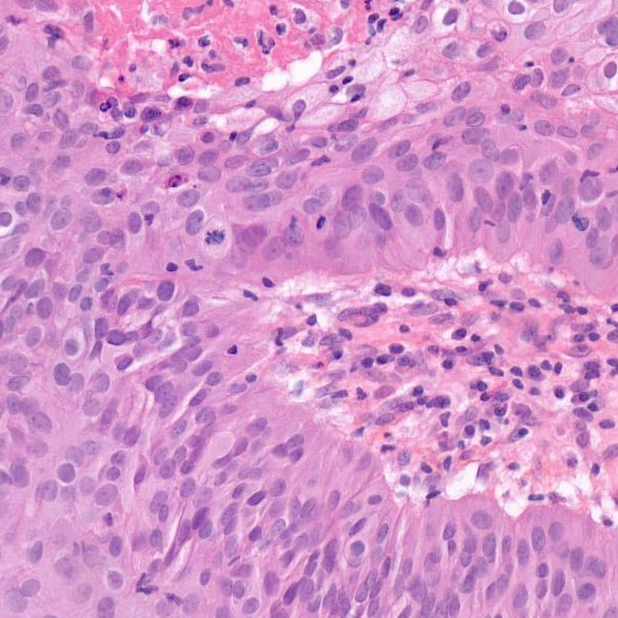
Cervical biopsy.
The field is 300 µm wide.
Invasive squamous carcinoma.